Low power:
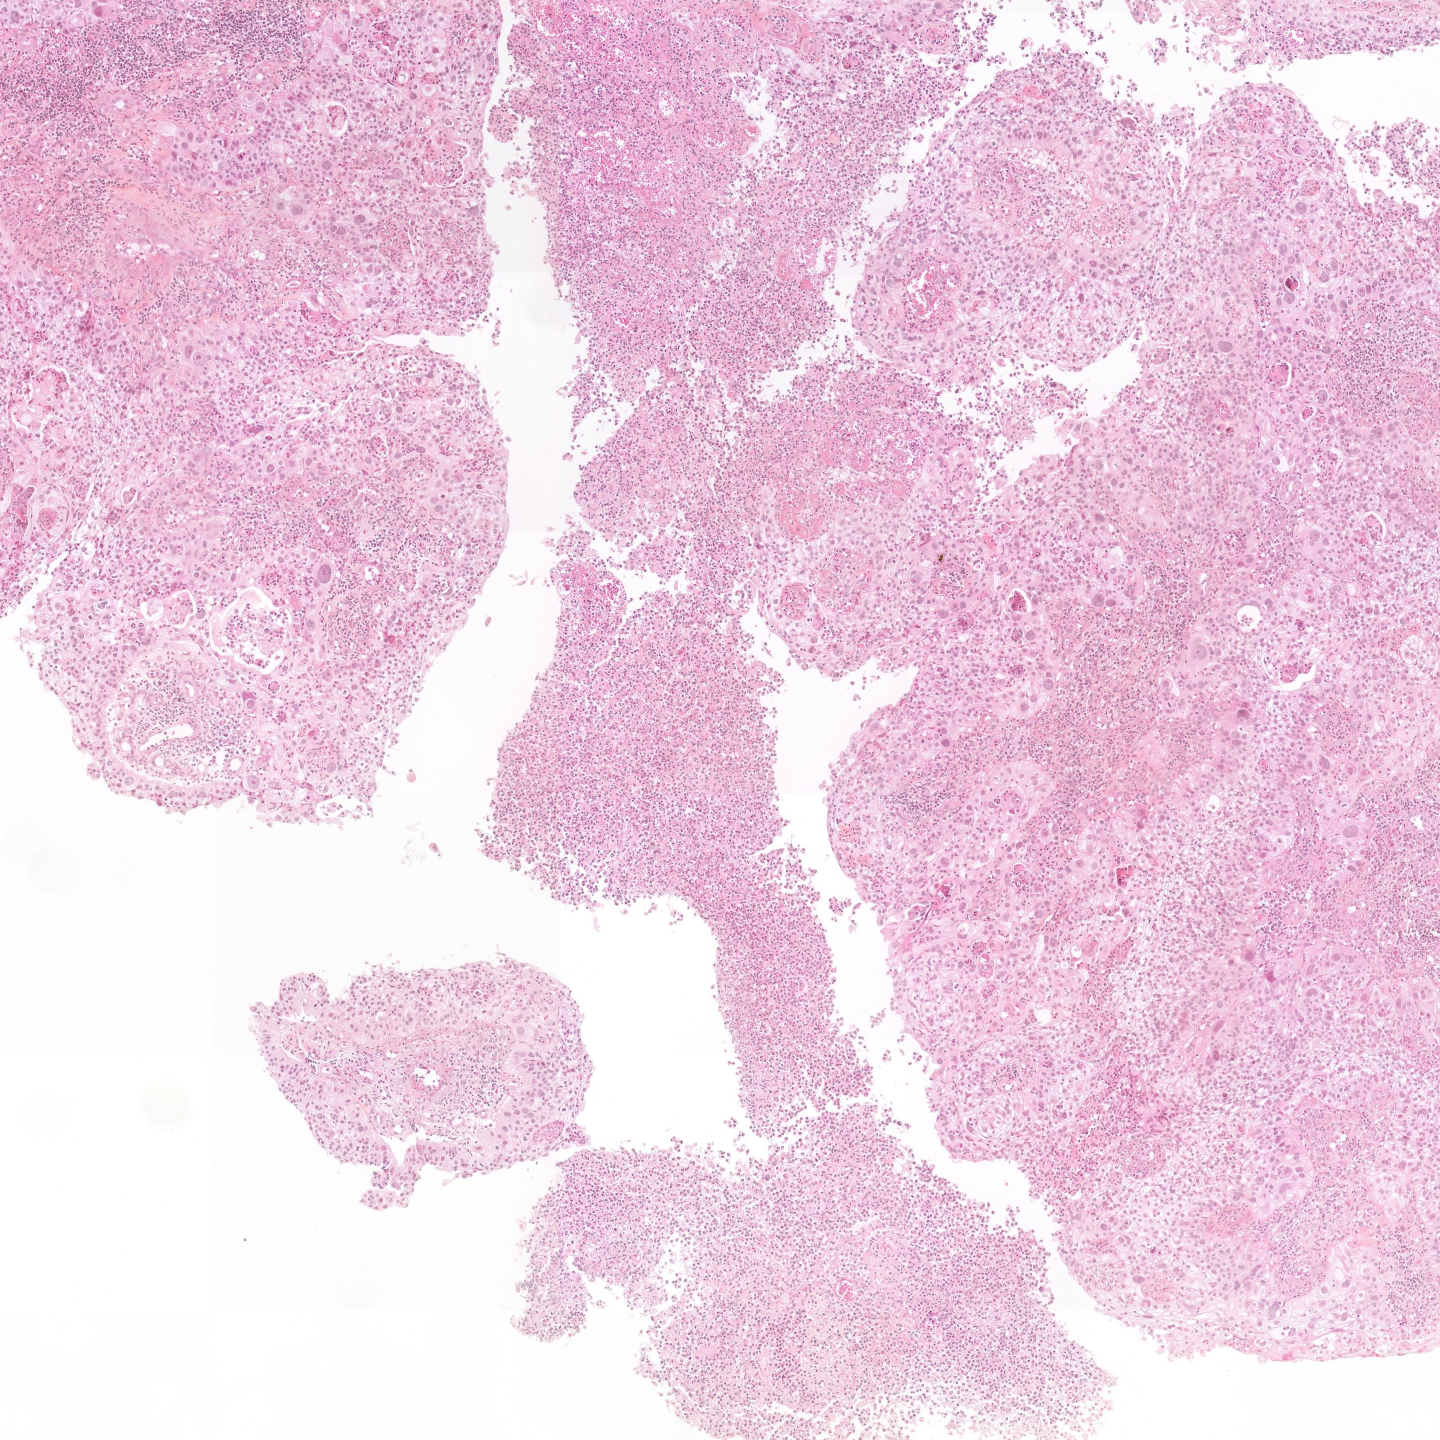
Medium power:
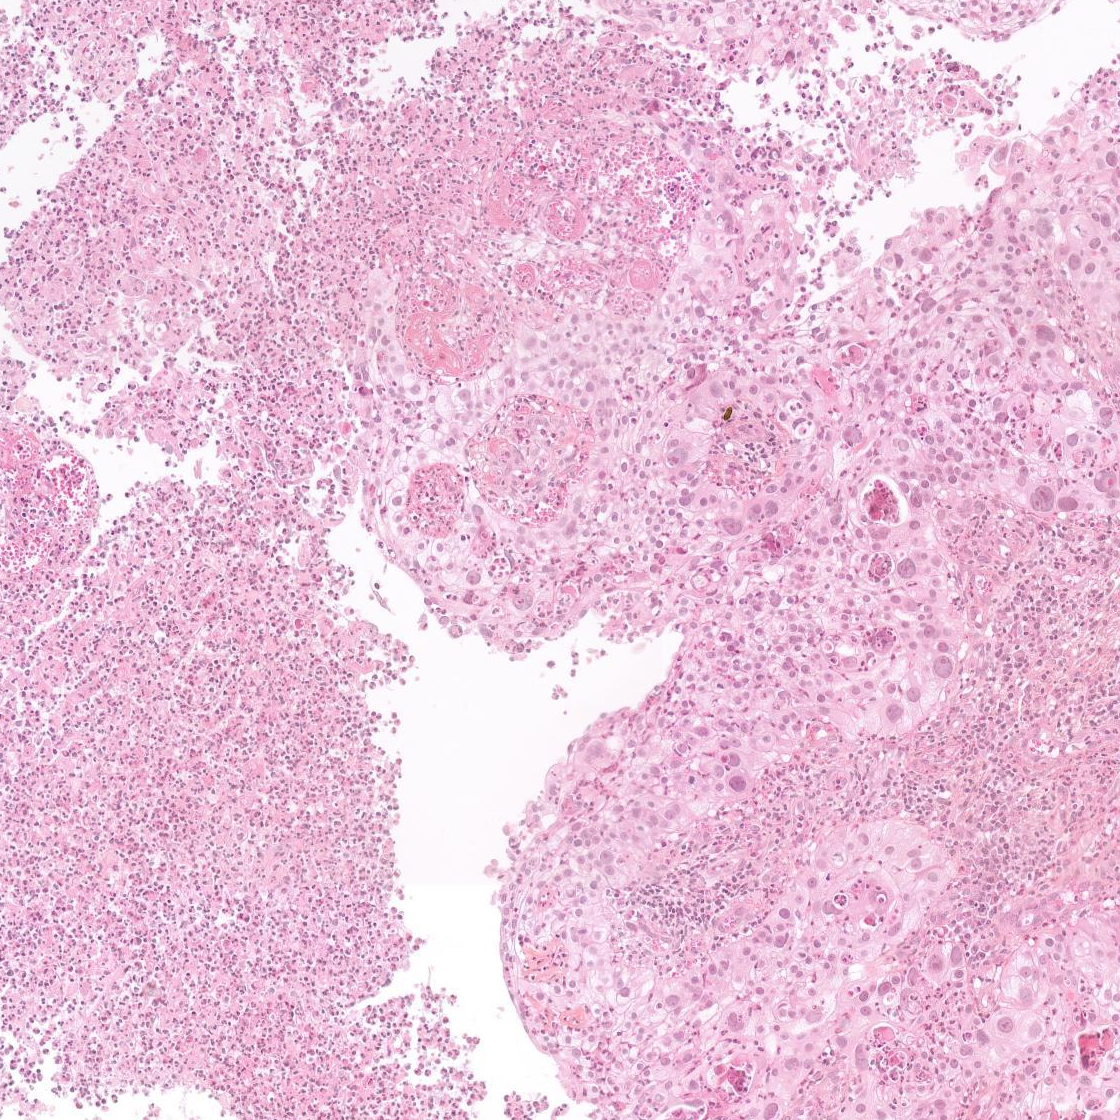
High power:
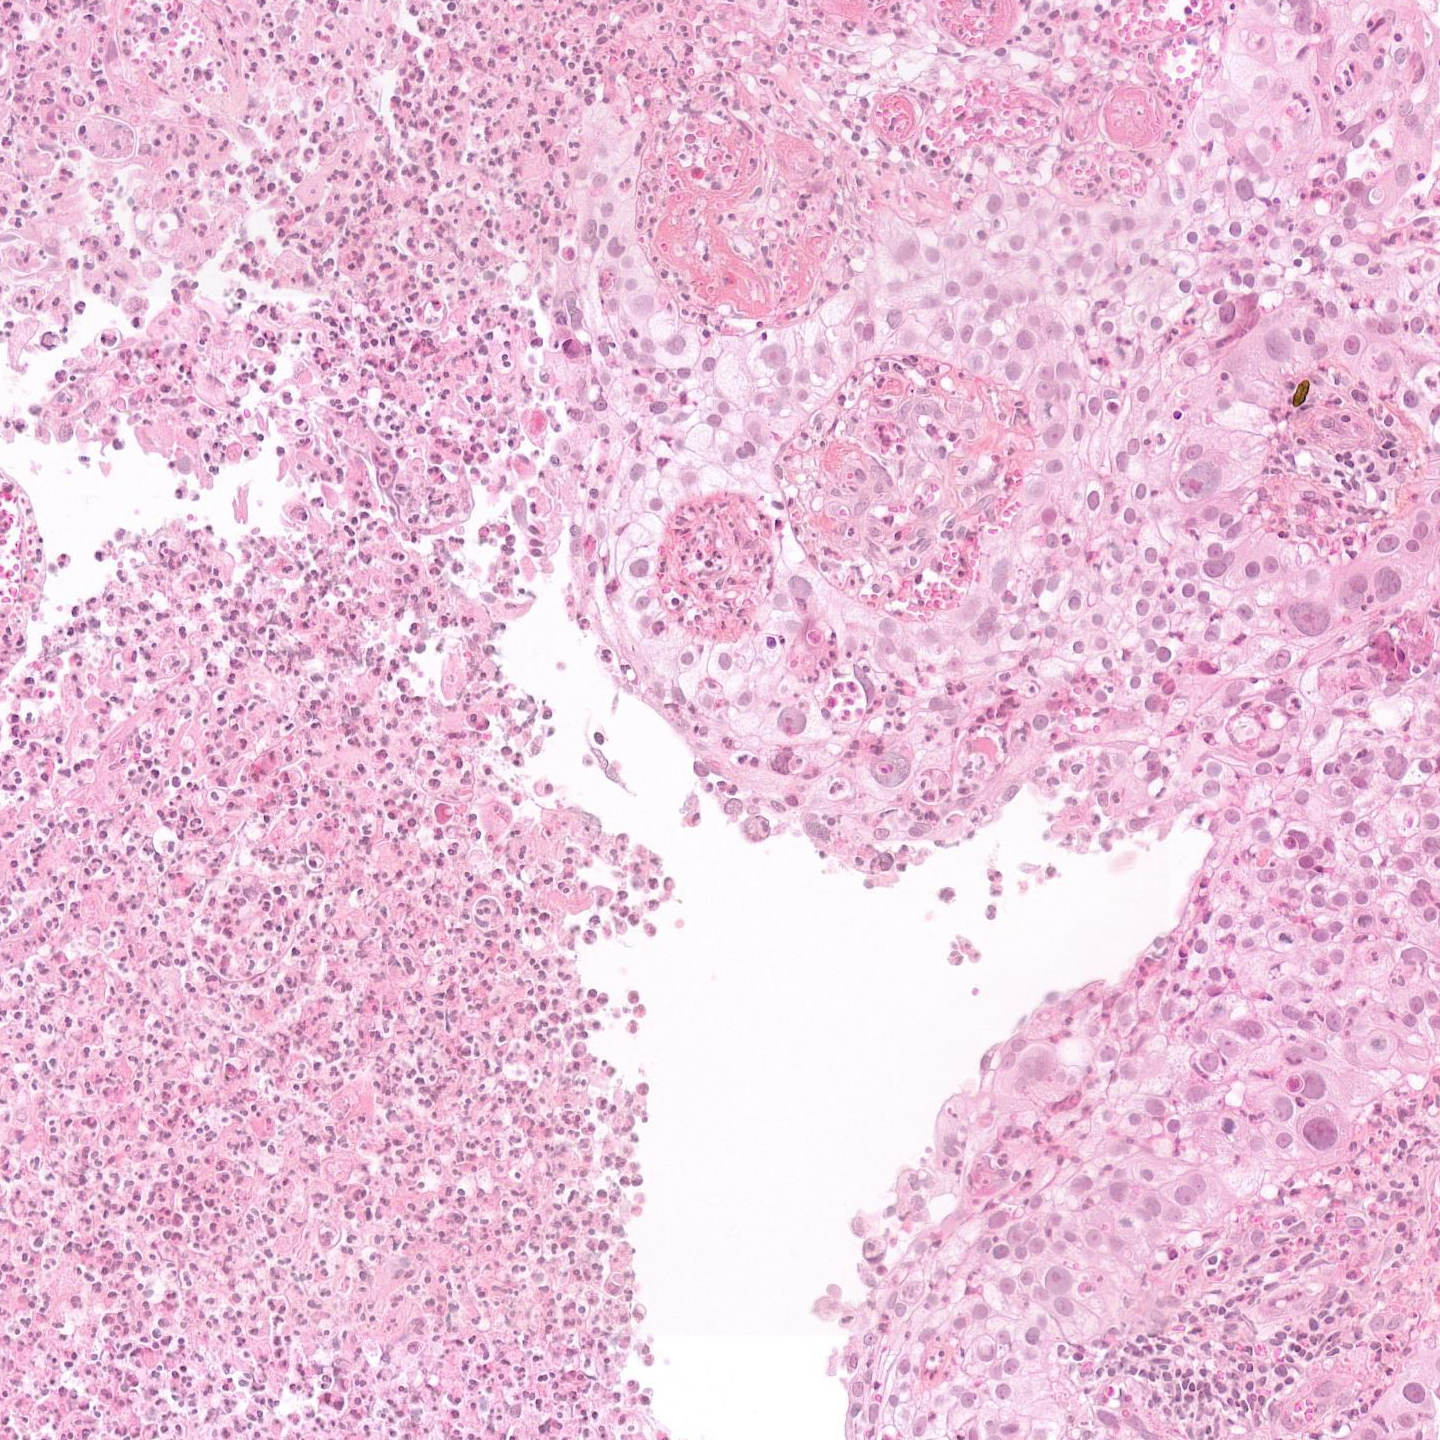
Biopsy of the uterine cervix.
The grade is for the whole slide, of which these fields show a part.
Most severe finding on the slide: invasive squamous carcinoma.